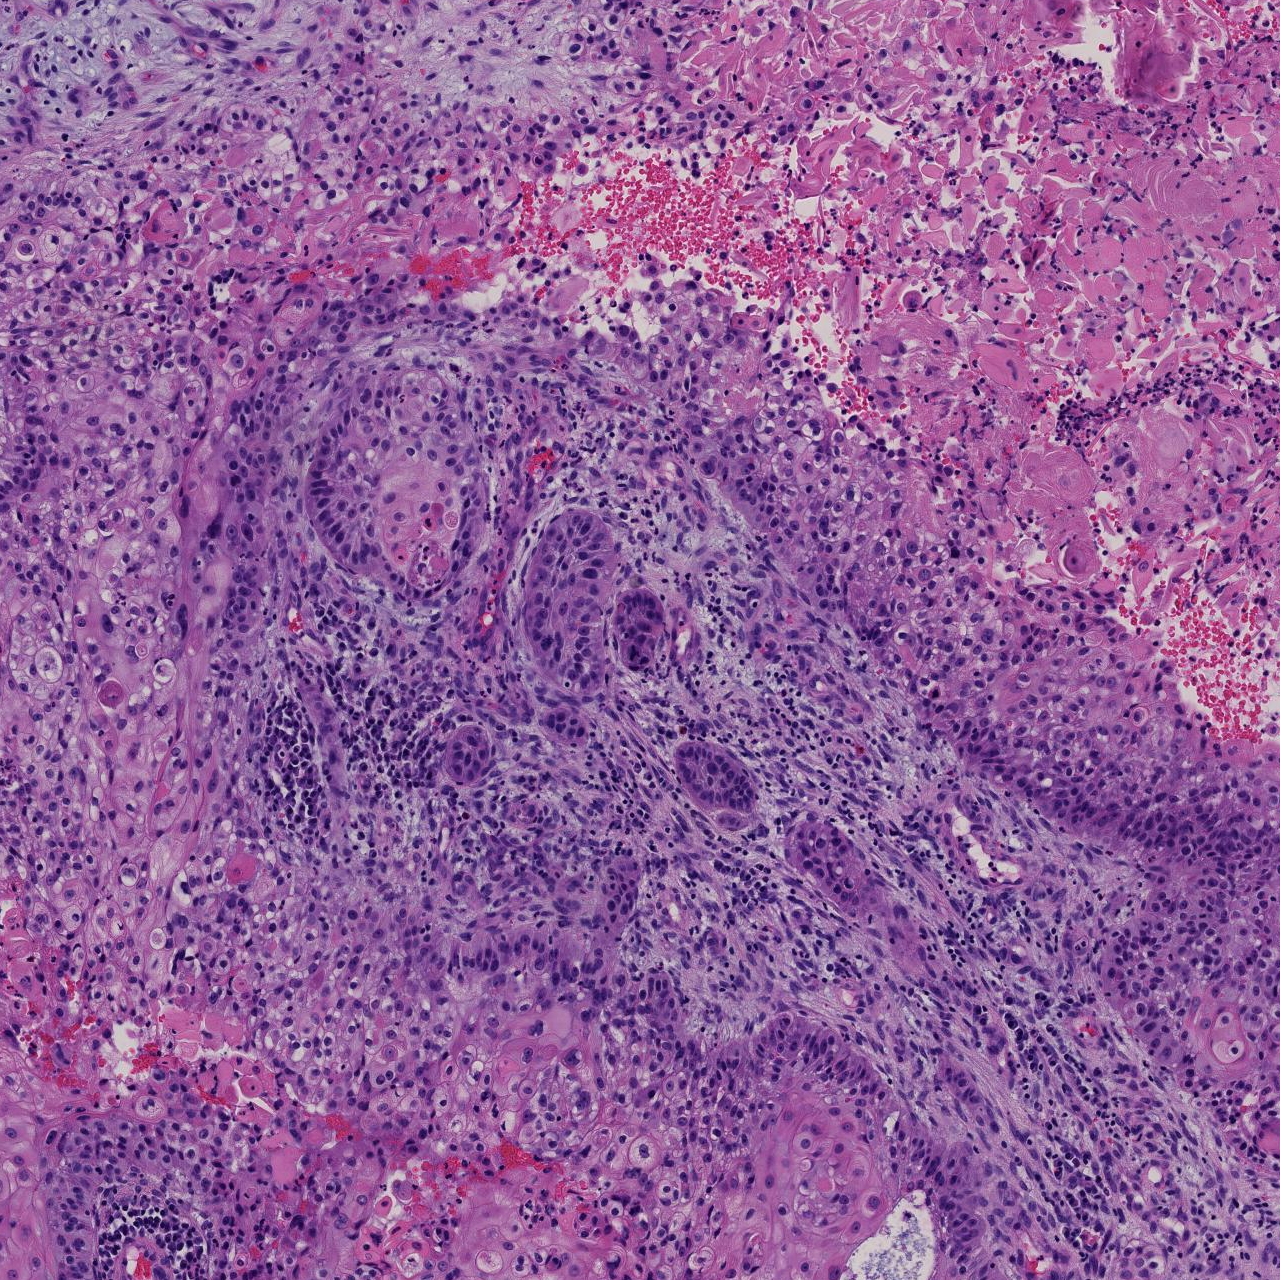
Cervical biopsy.
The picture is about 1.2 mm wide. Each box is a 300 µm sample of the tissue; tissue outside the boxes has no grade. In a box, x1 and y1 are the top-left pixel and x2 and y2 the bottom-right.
Invasive cancer (squamous carcinoma): x1=392 y1=408 x2=724 y2=739; x1=724 y1=754 x2=1056 y2=1085